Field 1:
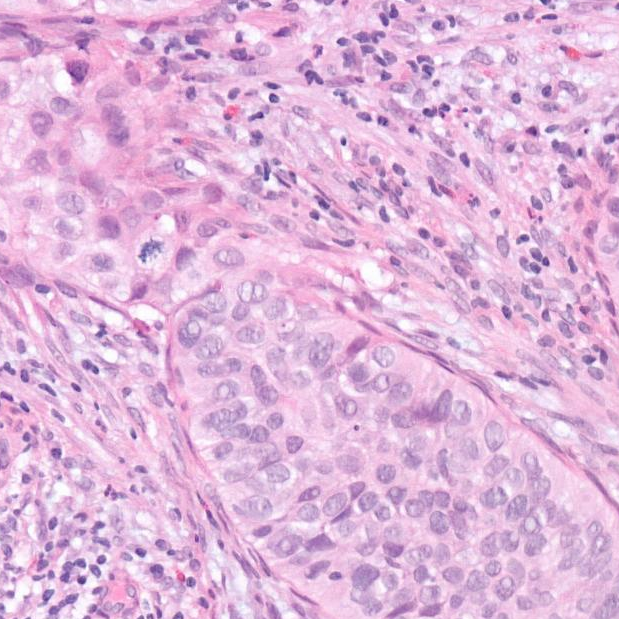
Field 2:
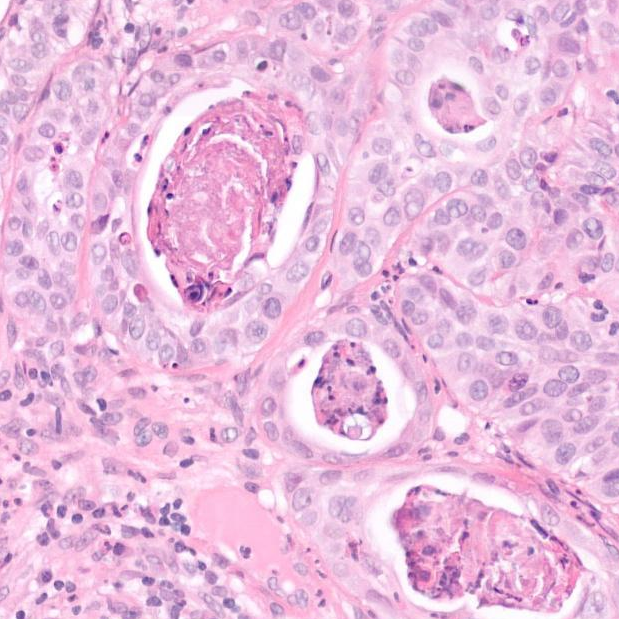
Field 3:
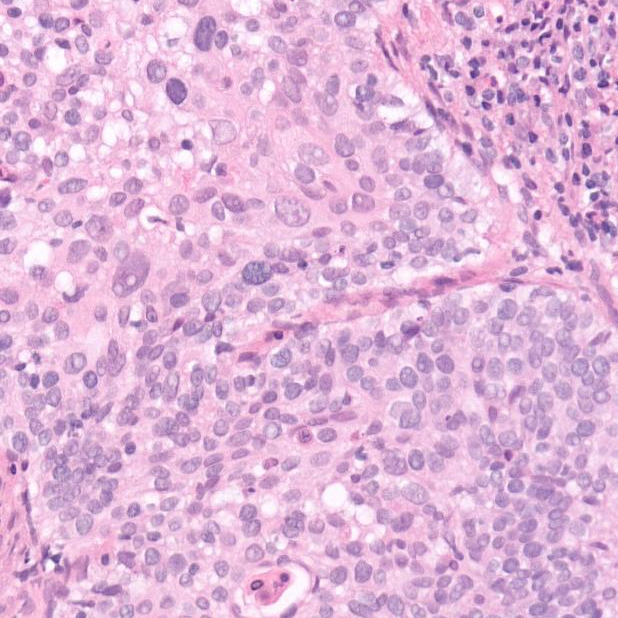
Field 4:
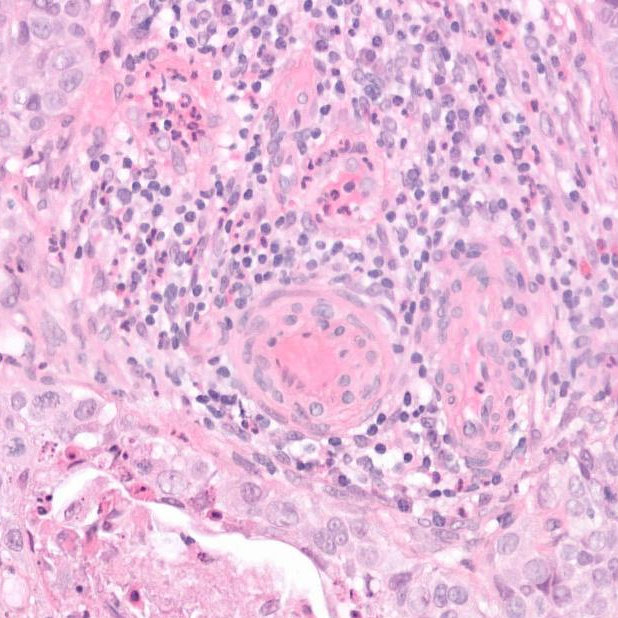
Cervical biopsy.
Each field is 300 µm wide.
Field 1: invasive squamous carcinoma.
Field 2: invasive squamous carcinoma.
Field 3: invasive squamous carcinoma.
Field 4: invasive squamous carcinoma.